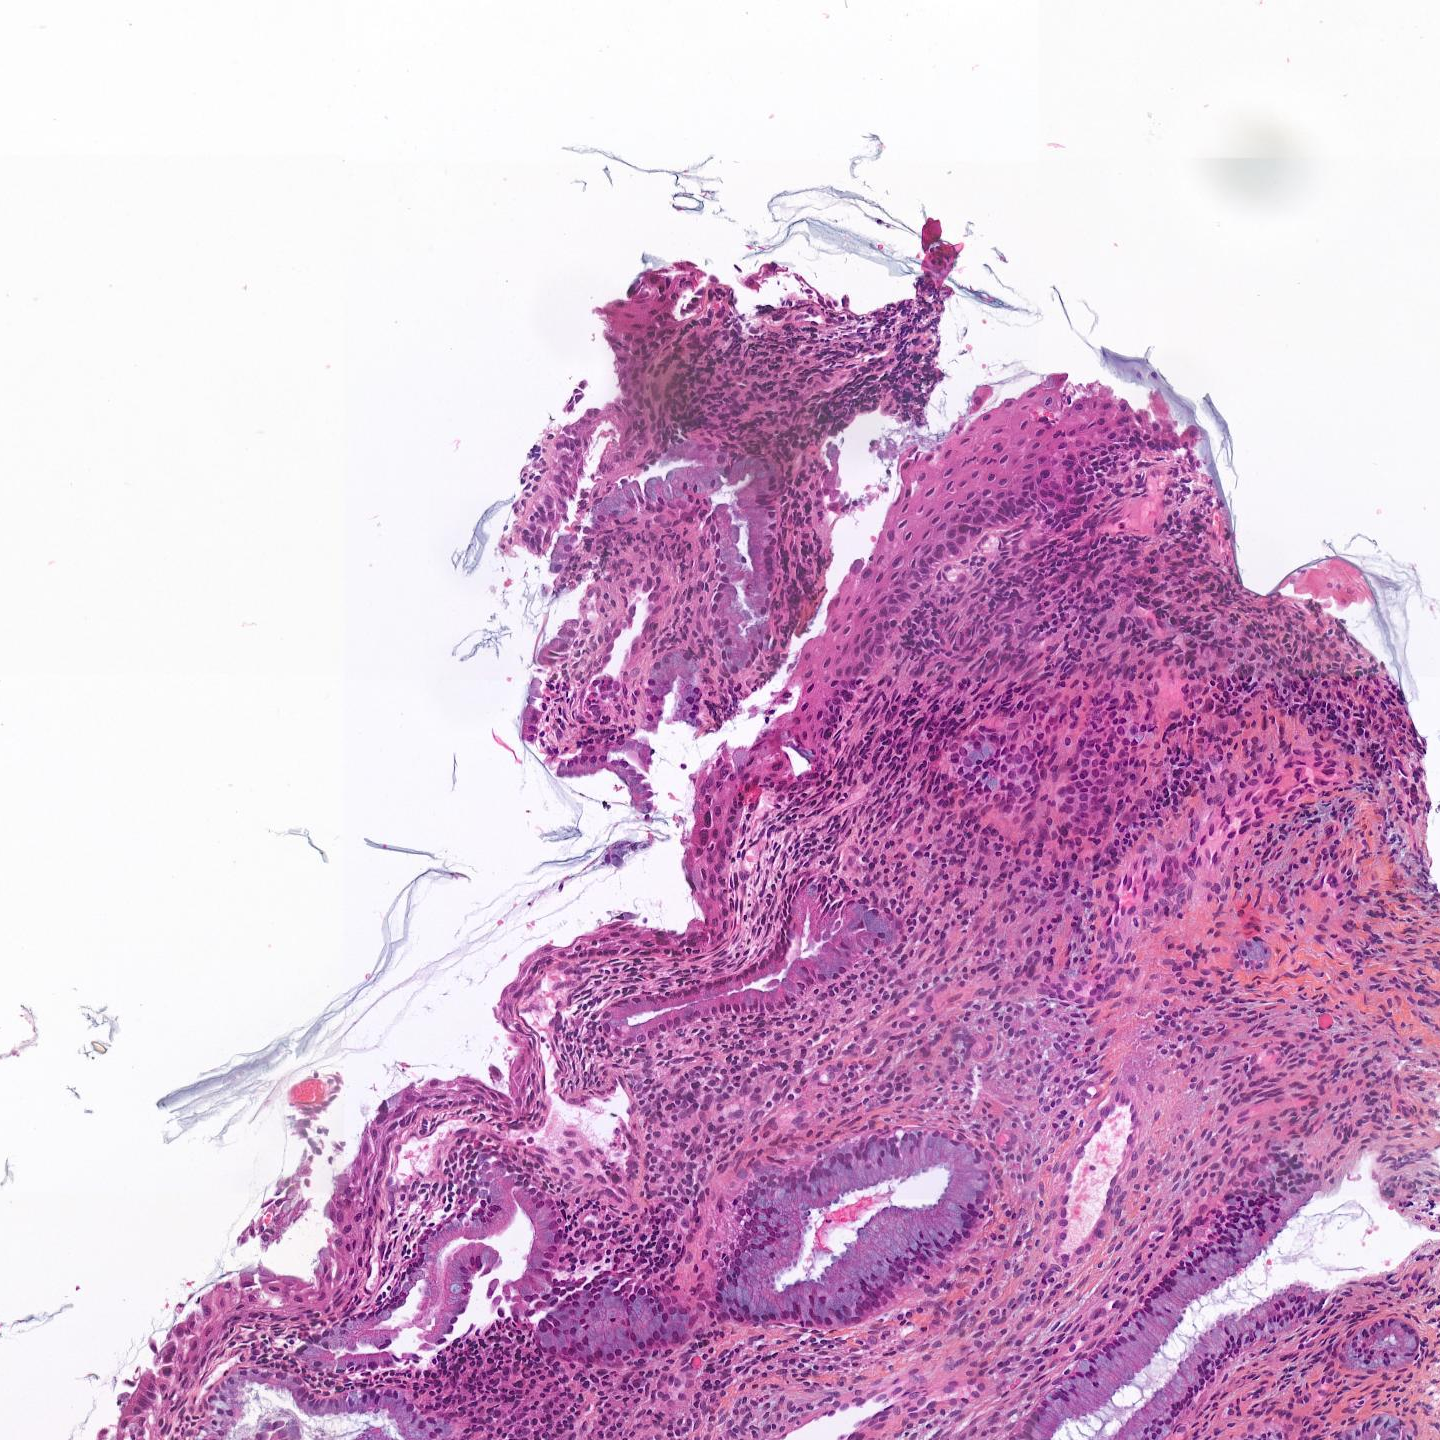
Biopsy of the uterine cervix.
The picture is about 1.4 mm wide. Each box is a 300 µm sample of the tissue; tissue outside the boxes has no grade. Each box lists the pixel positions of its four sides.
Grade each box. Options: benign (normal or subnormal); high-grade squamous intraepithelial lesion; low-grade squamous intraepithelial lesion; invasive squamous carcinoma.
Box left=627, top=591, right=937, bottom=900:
Benign (normal or subnormal).
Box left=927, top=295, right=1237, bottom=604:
Benign (normal or subnormal).